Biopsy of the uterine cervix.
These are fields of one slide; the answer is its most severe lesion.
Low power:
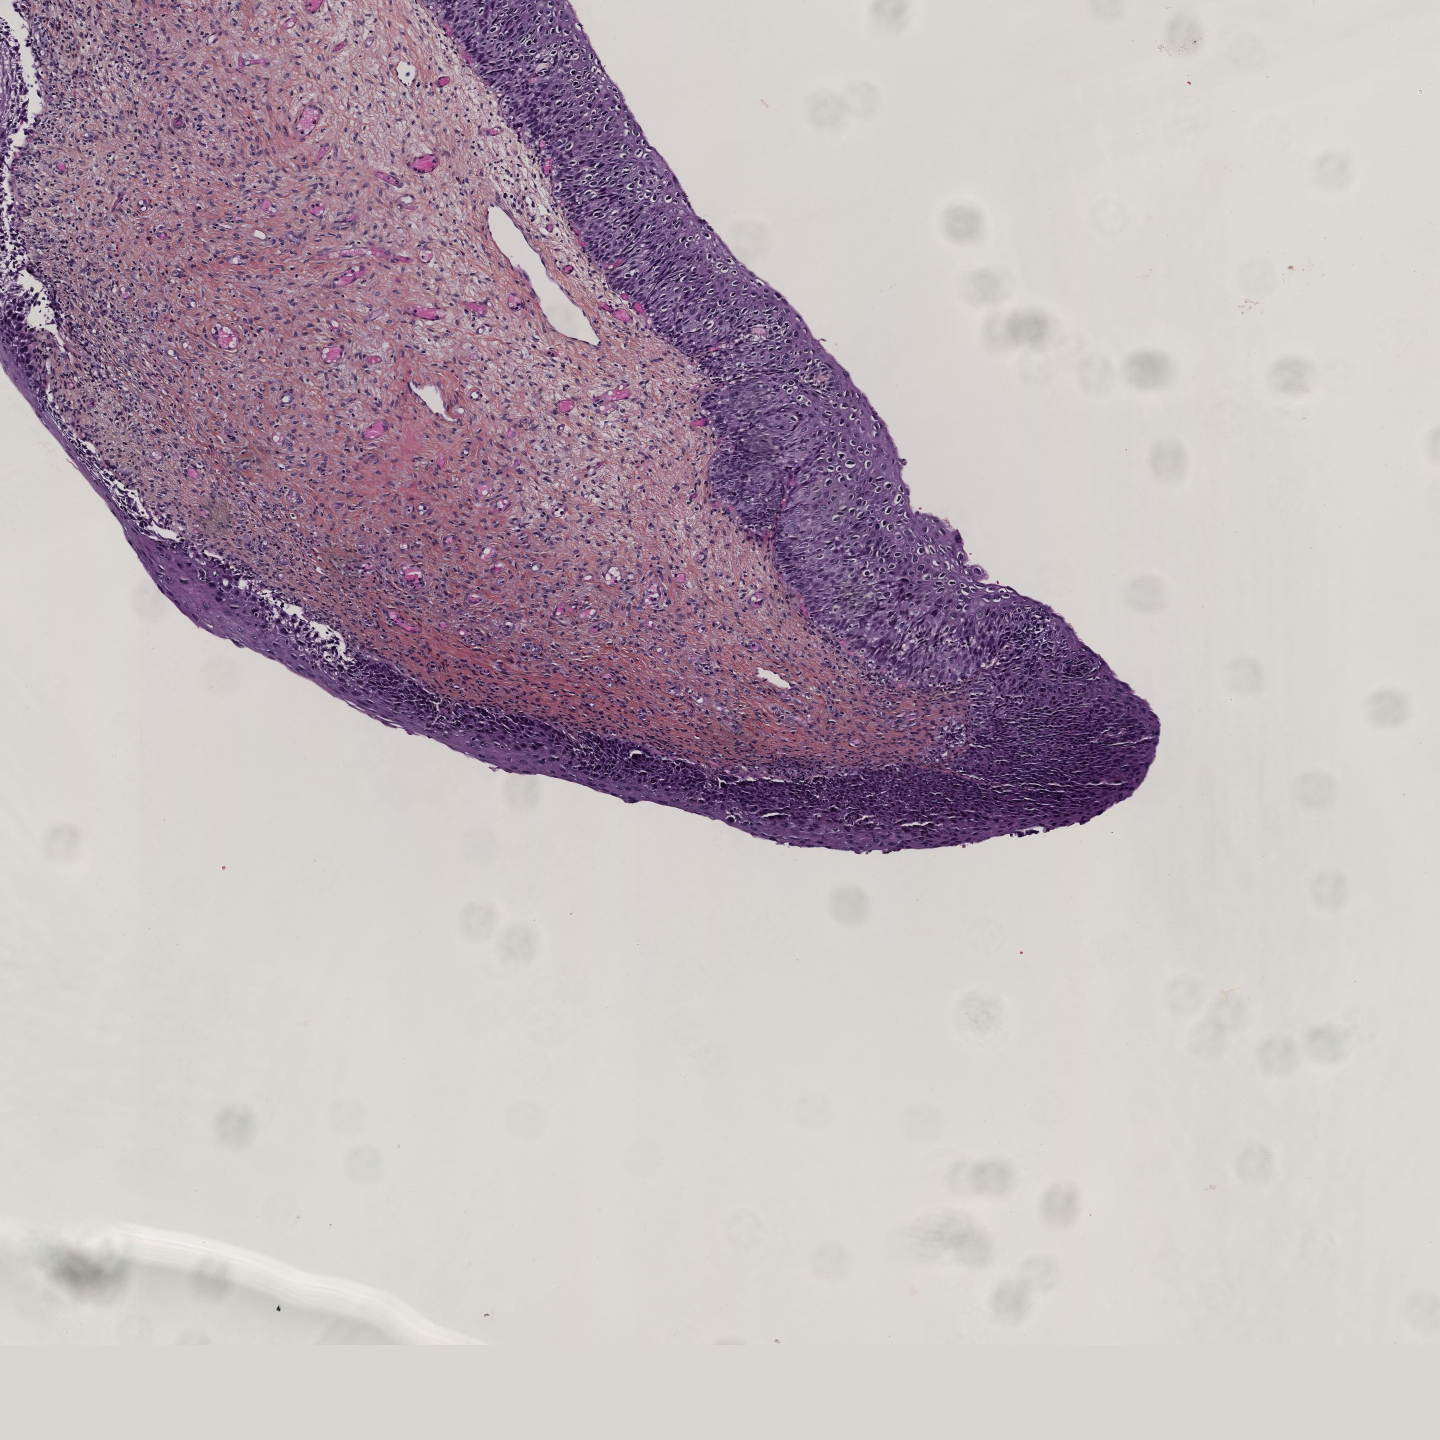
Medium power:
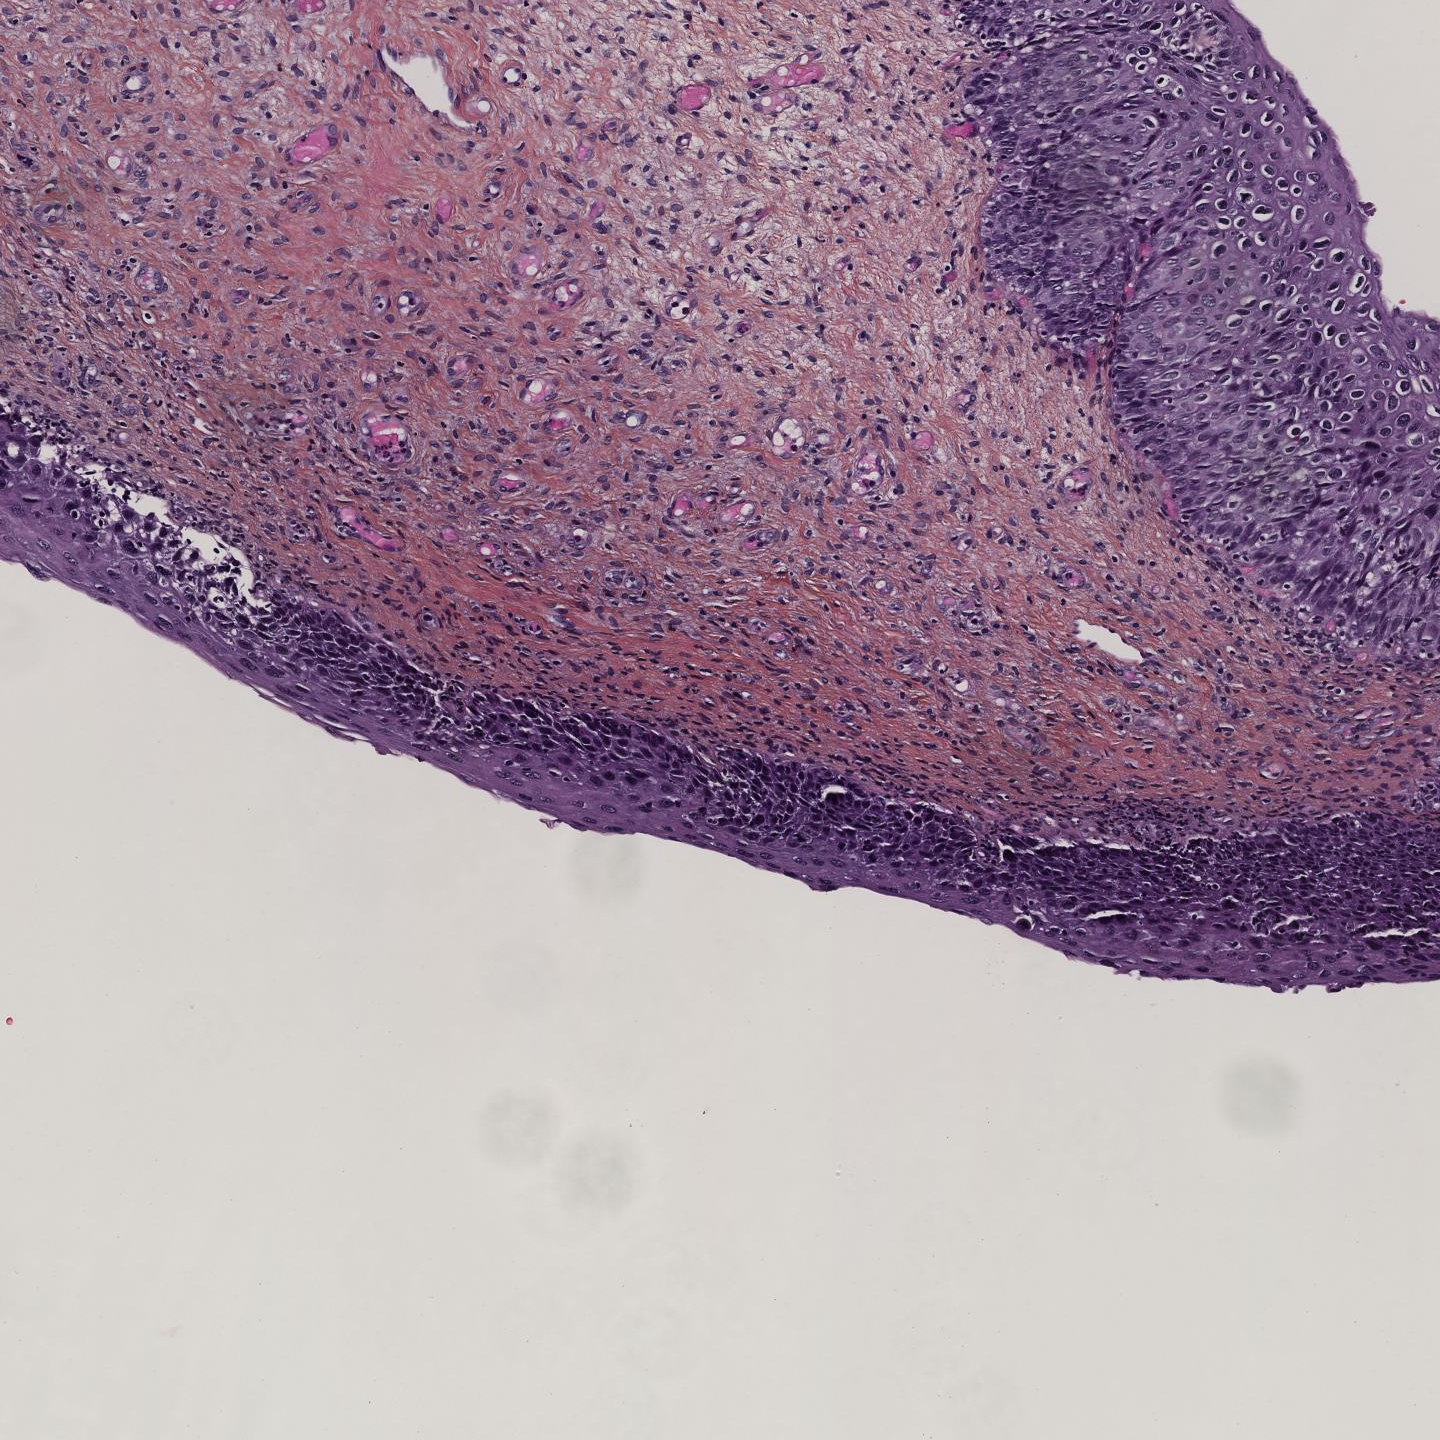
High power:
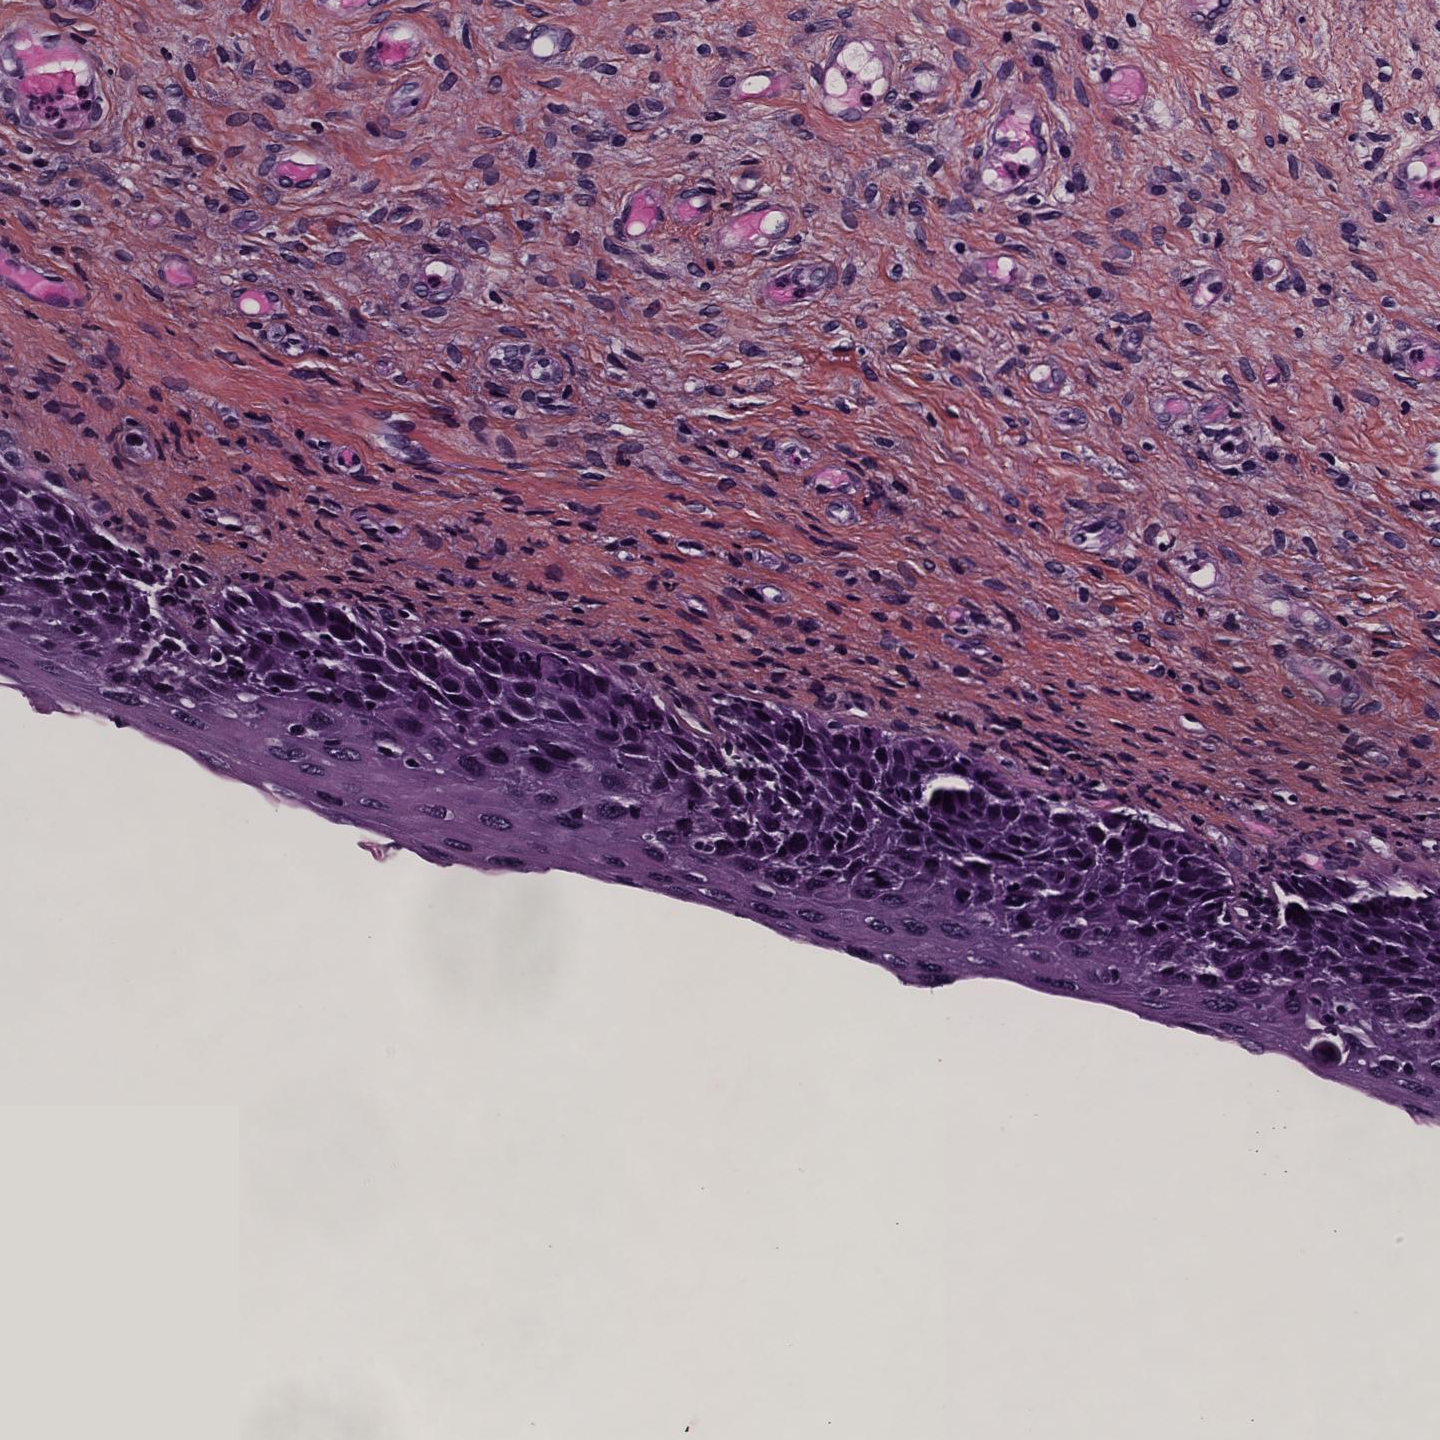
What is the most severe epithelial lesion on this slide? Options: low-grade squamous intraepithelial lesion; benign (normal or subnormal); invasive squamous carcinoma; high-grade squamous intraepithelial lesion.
High-grade squamous intraepithelial lesion.